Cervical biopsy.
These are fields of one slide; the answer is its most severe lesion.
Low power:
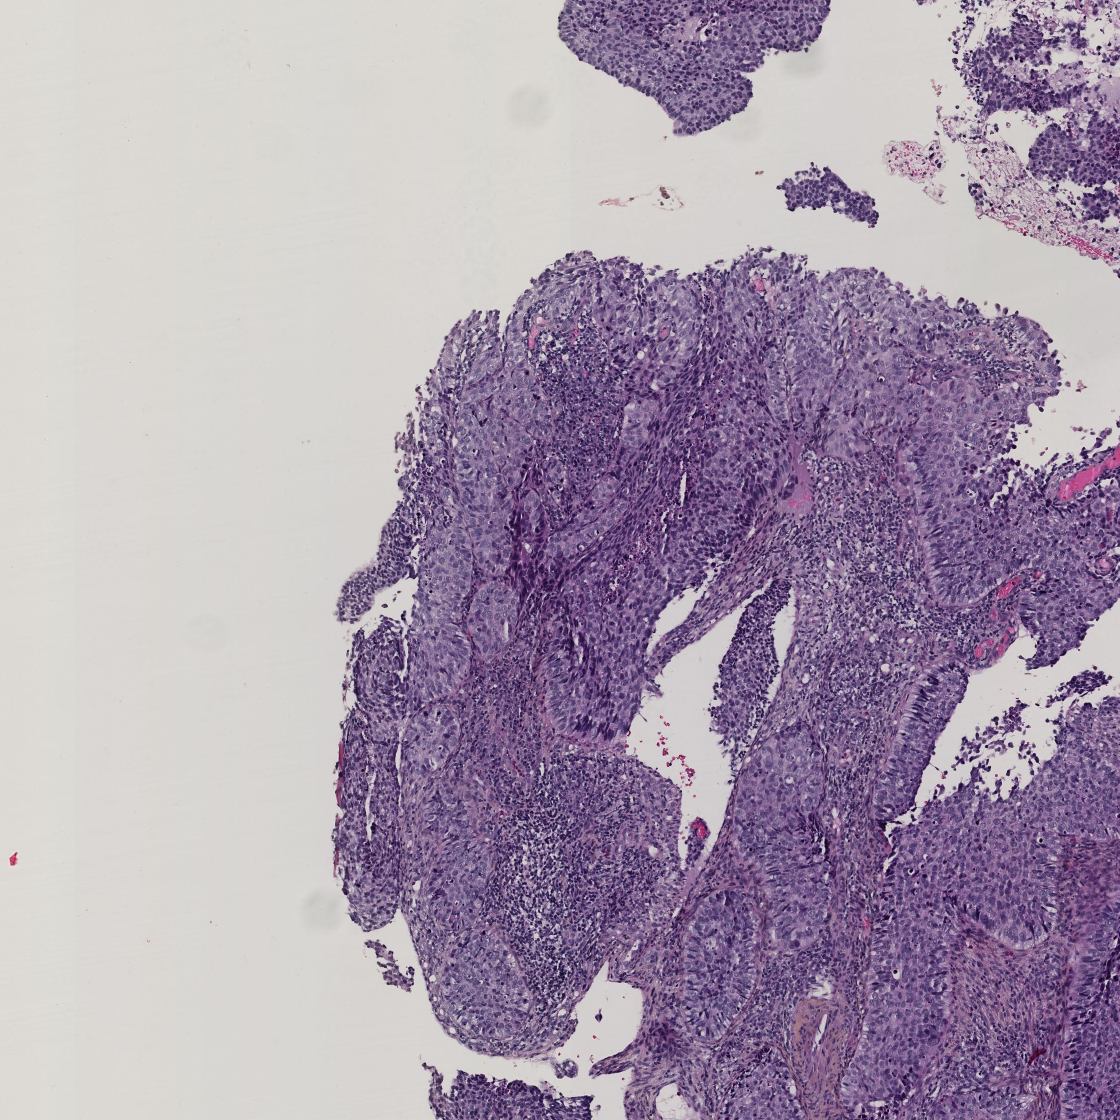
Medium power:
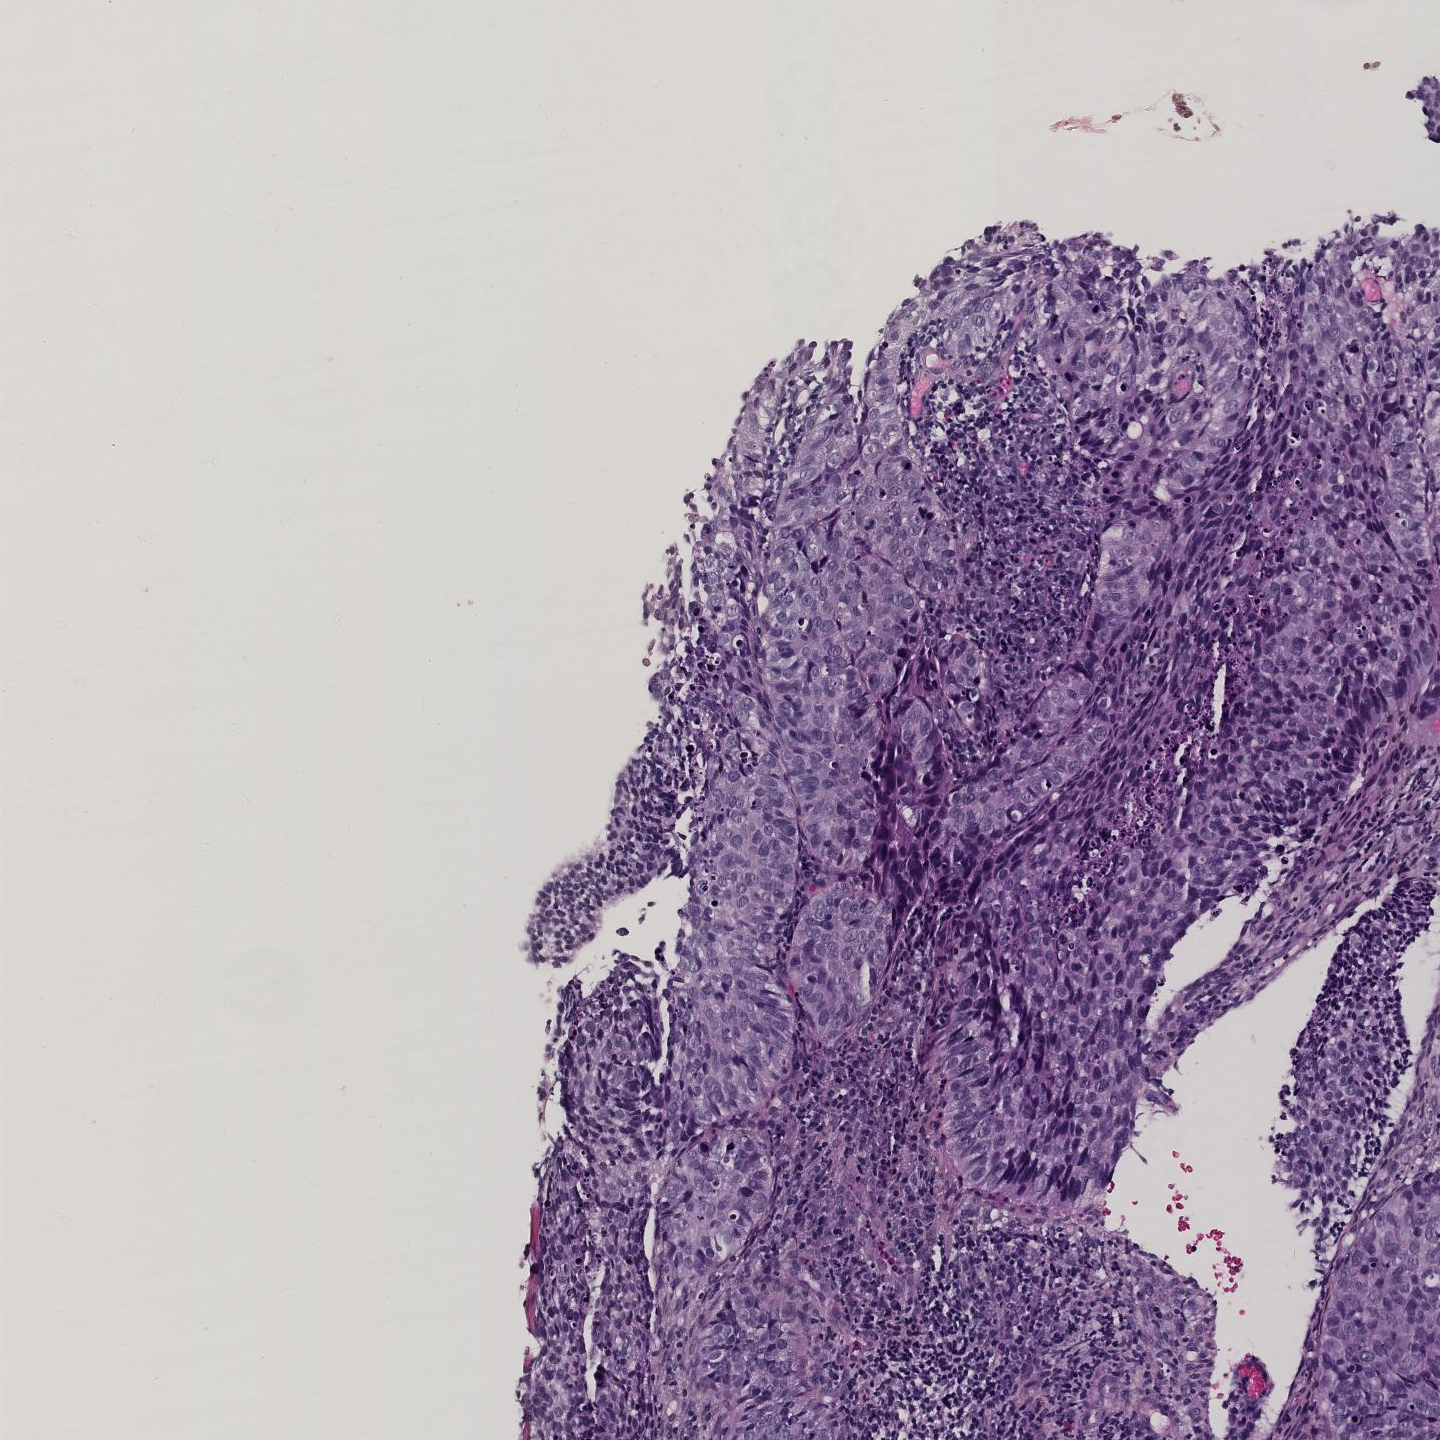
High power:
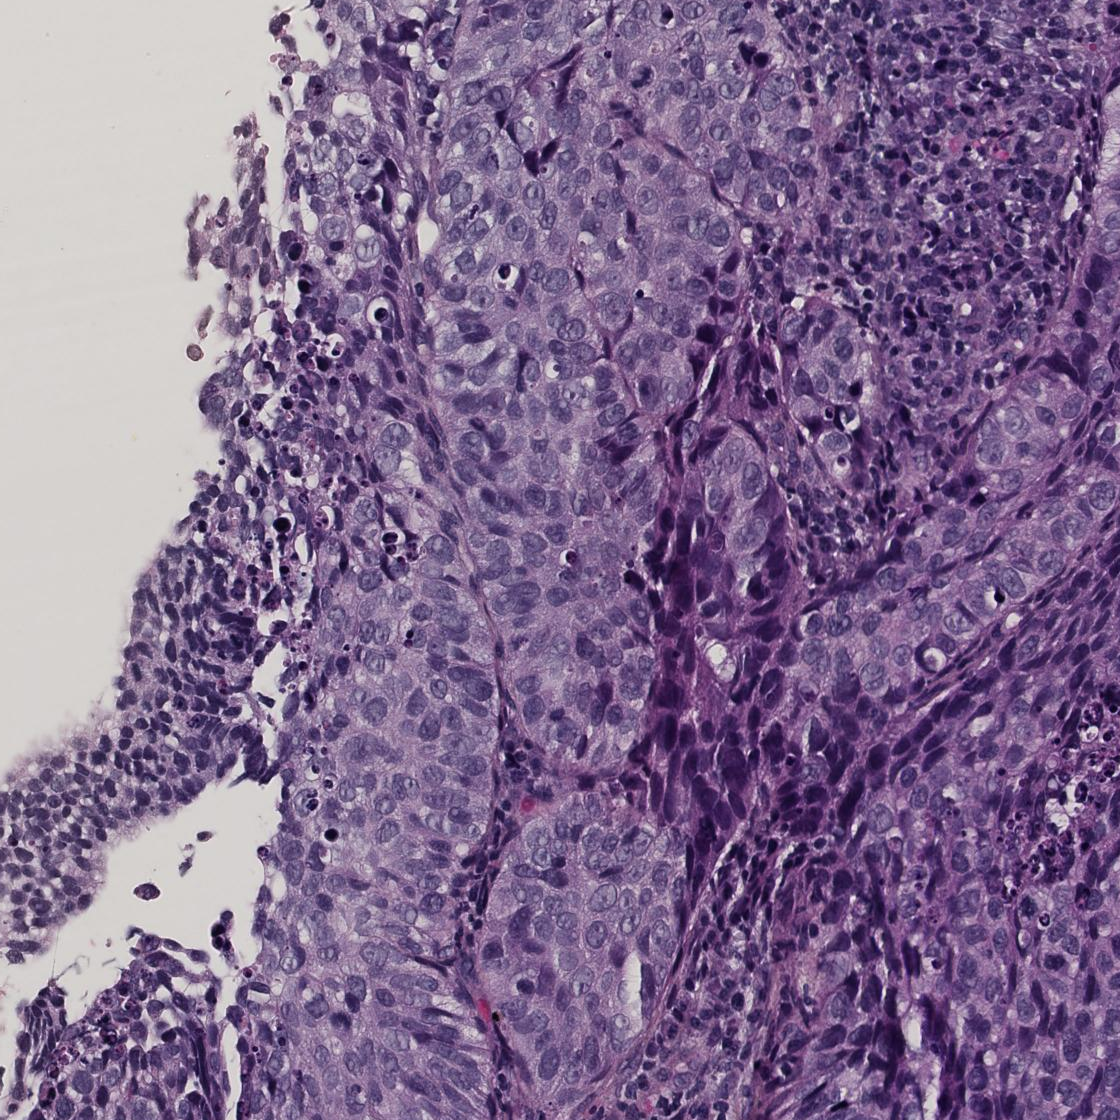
Invasive squamous carcinoma.